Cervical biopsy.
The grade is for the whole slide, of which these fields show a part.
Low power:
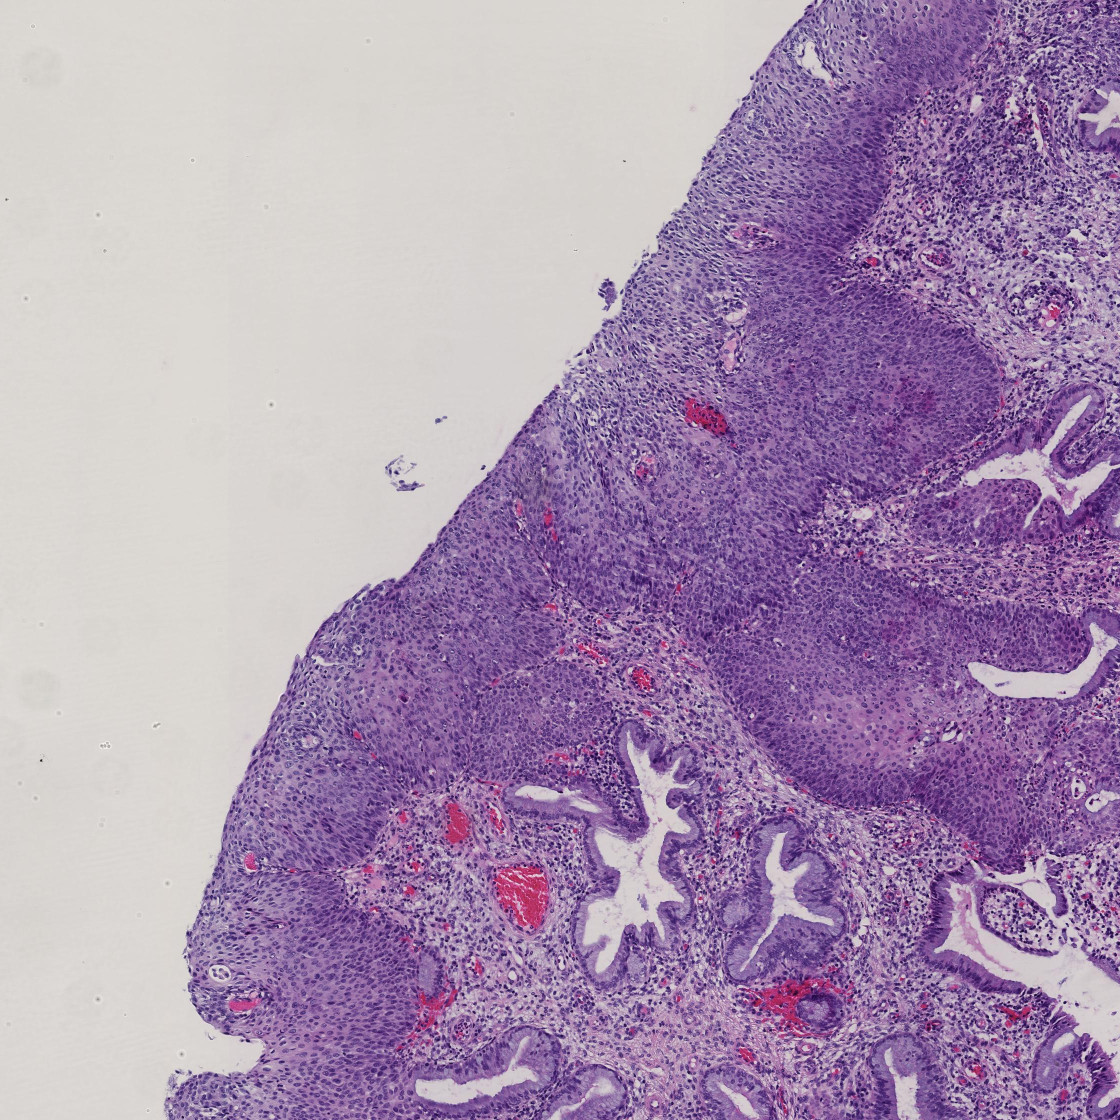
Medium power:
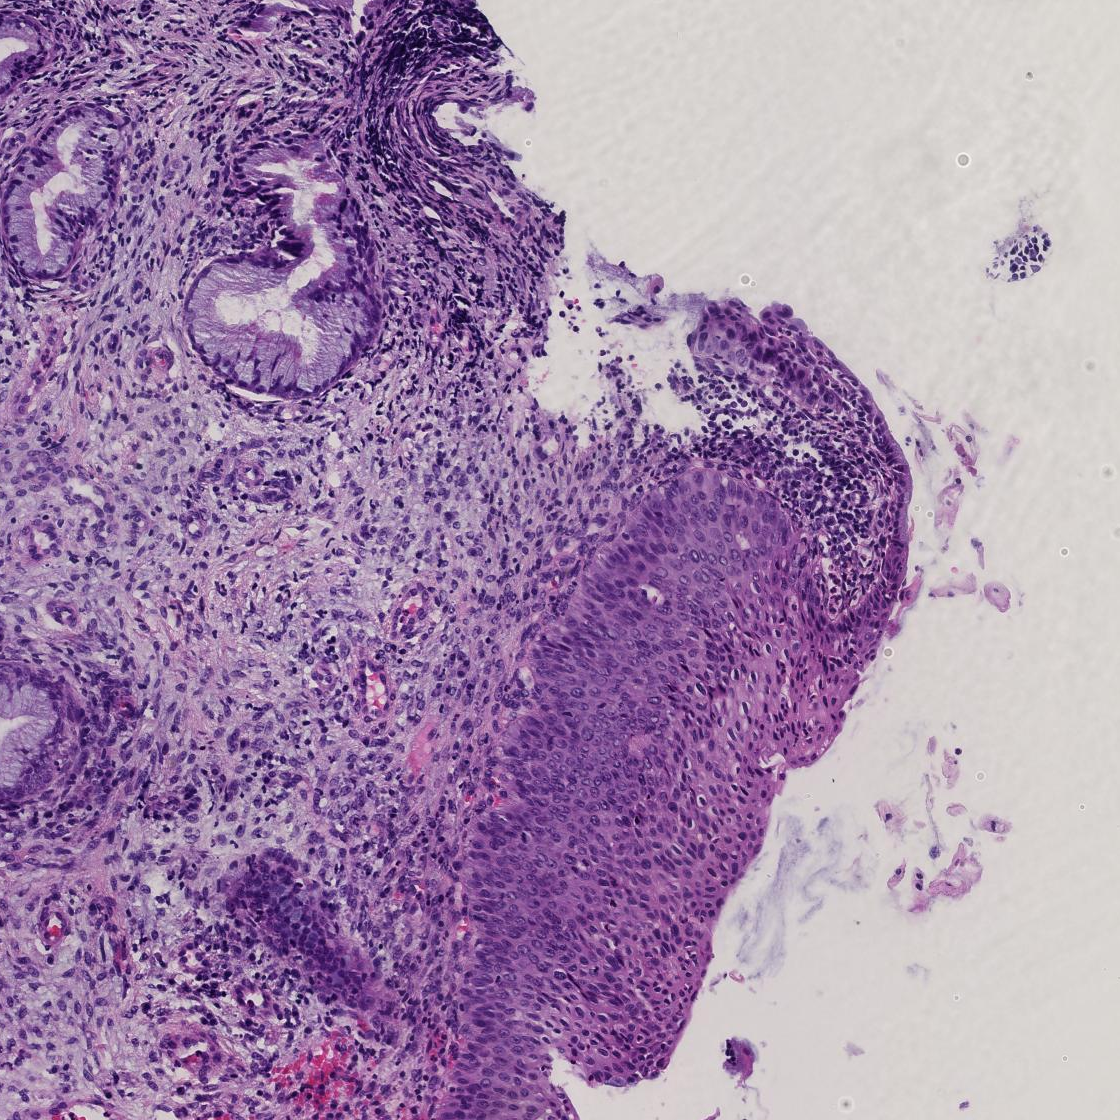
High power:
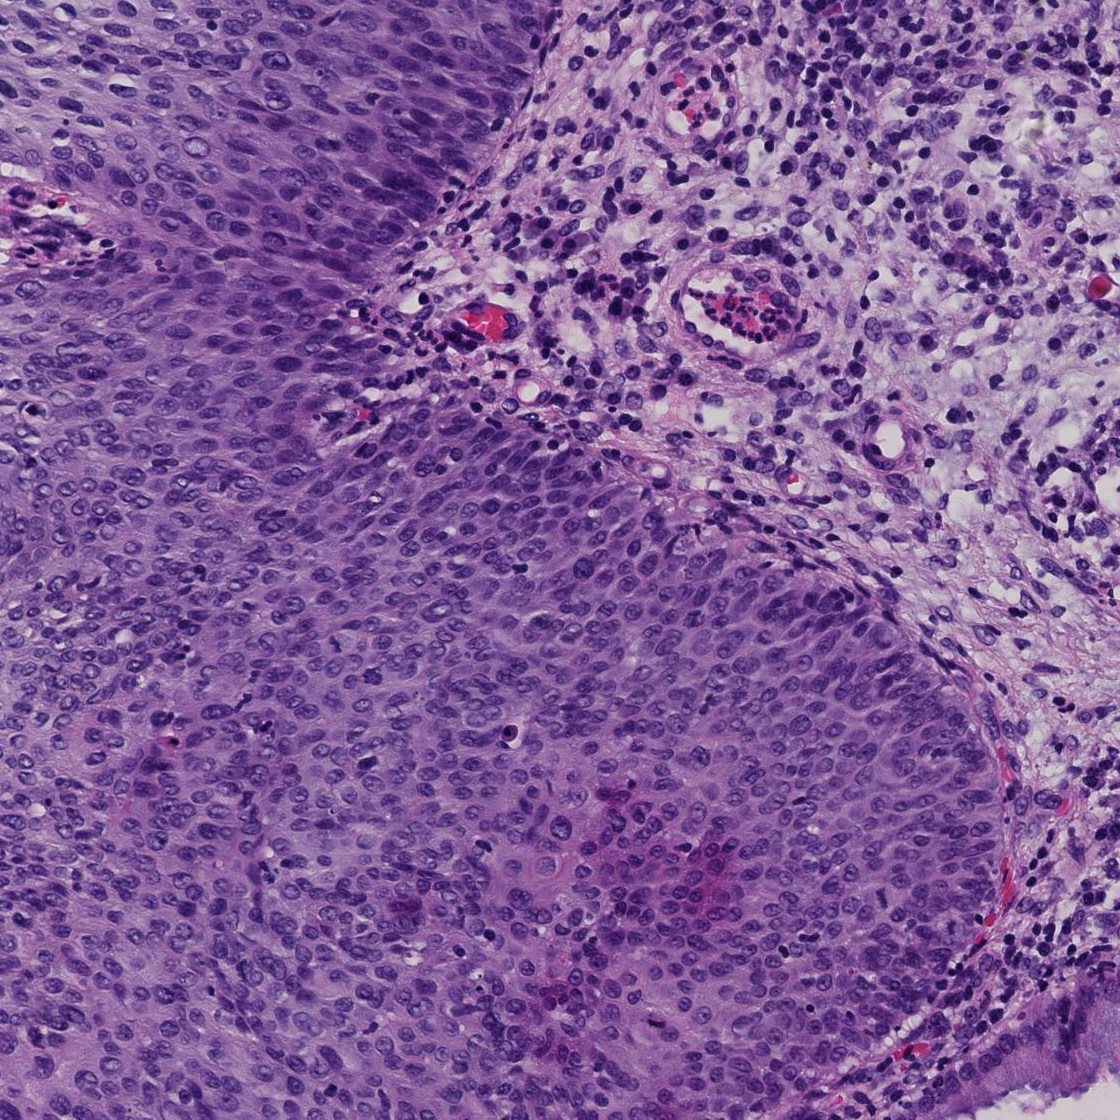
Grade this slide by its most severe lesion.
Slide grade: high-grade squamous intraepithelial lesion.